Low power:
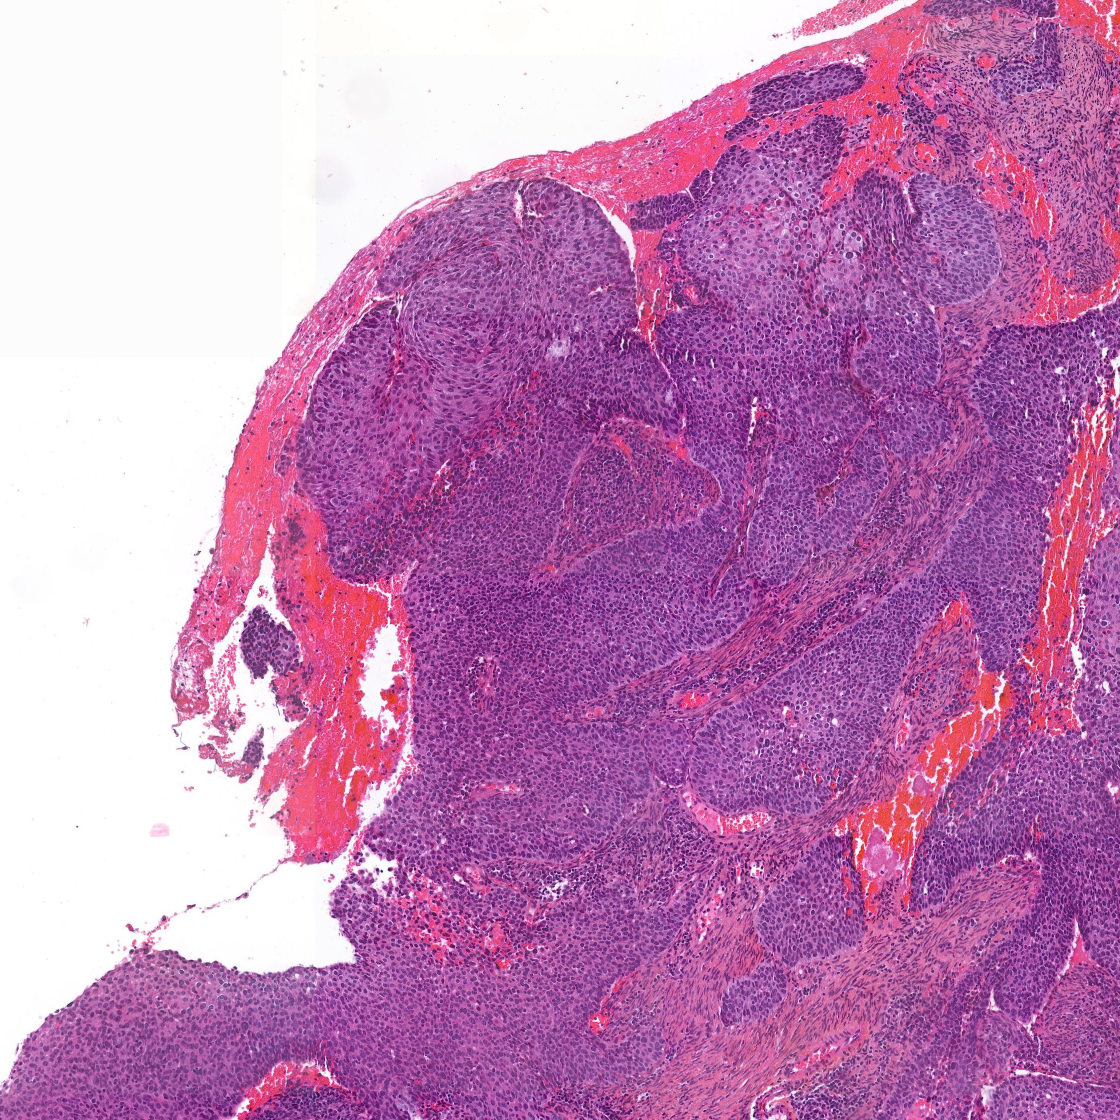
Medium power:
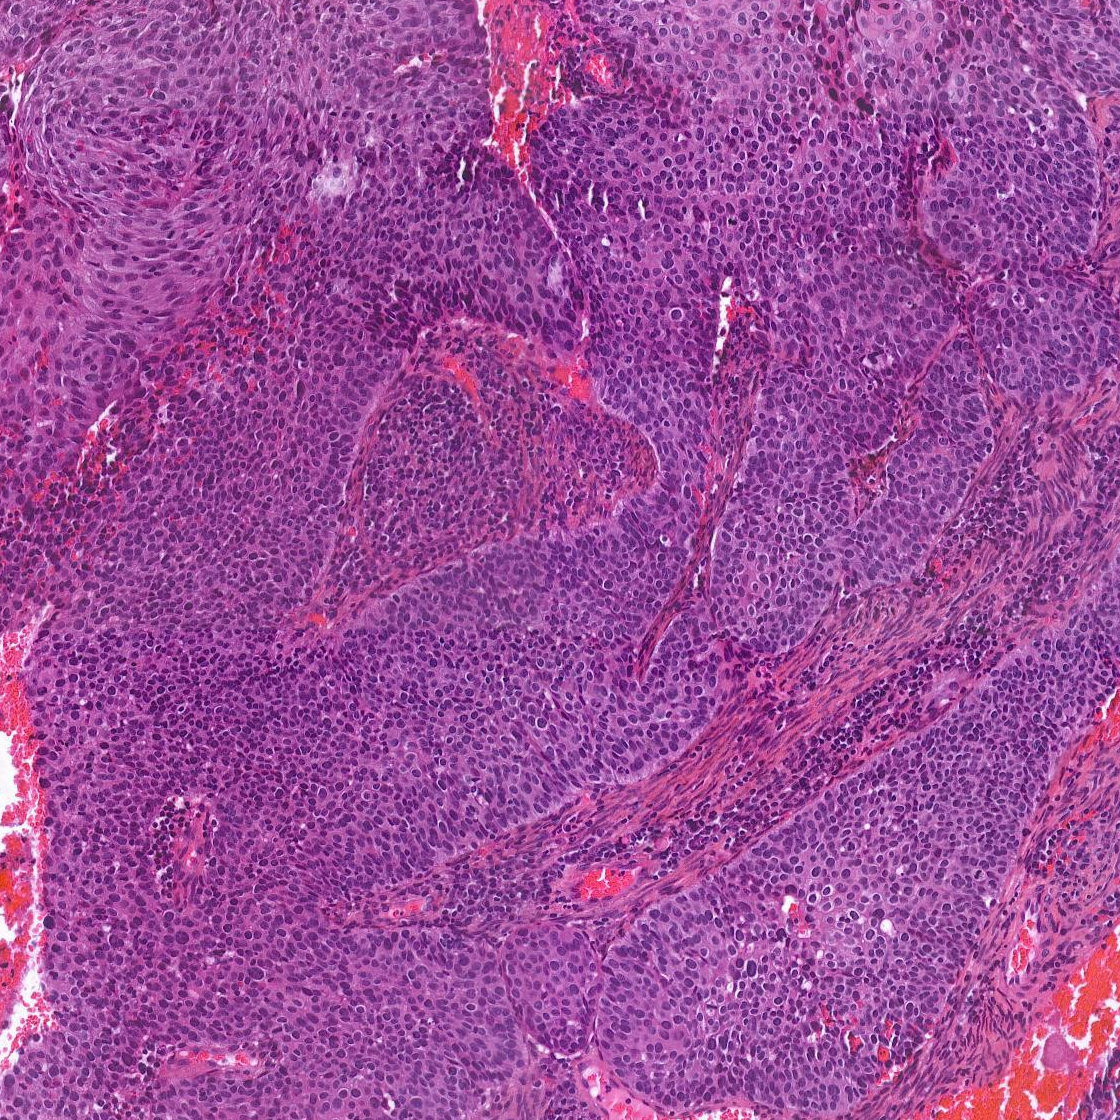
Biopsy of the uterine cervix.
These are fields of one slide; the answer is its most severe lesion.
Invasive squamous carcinoma.